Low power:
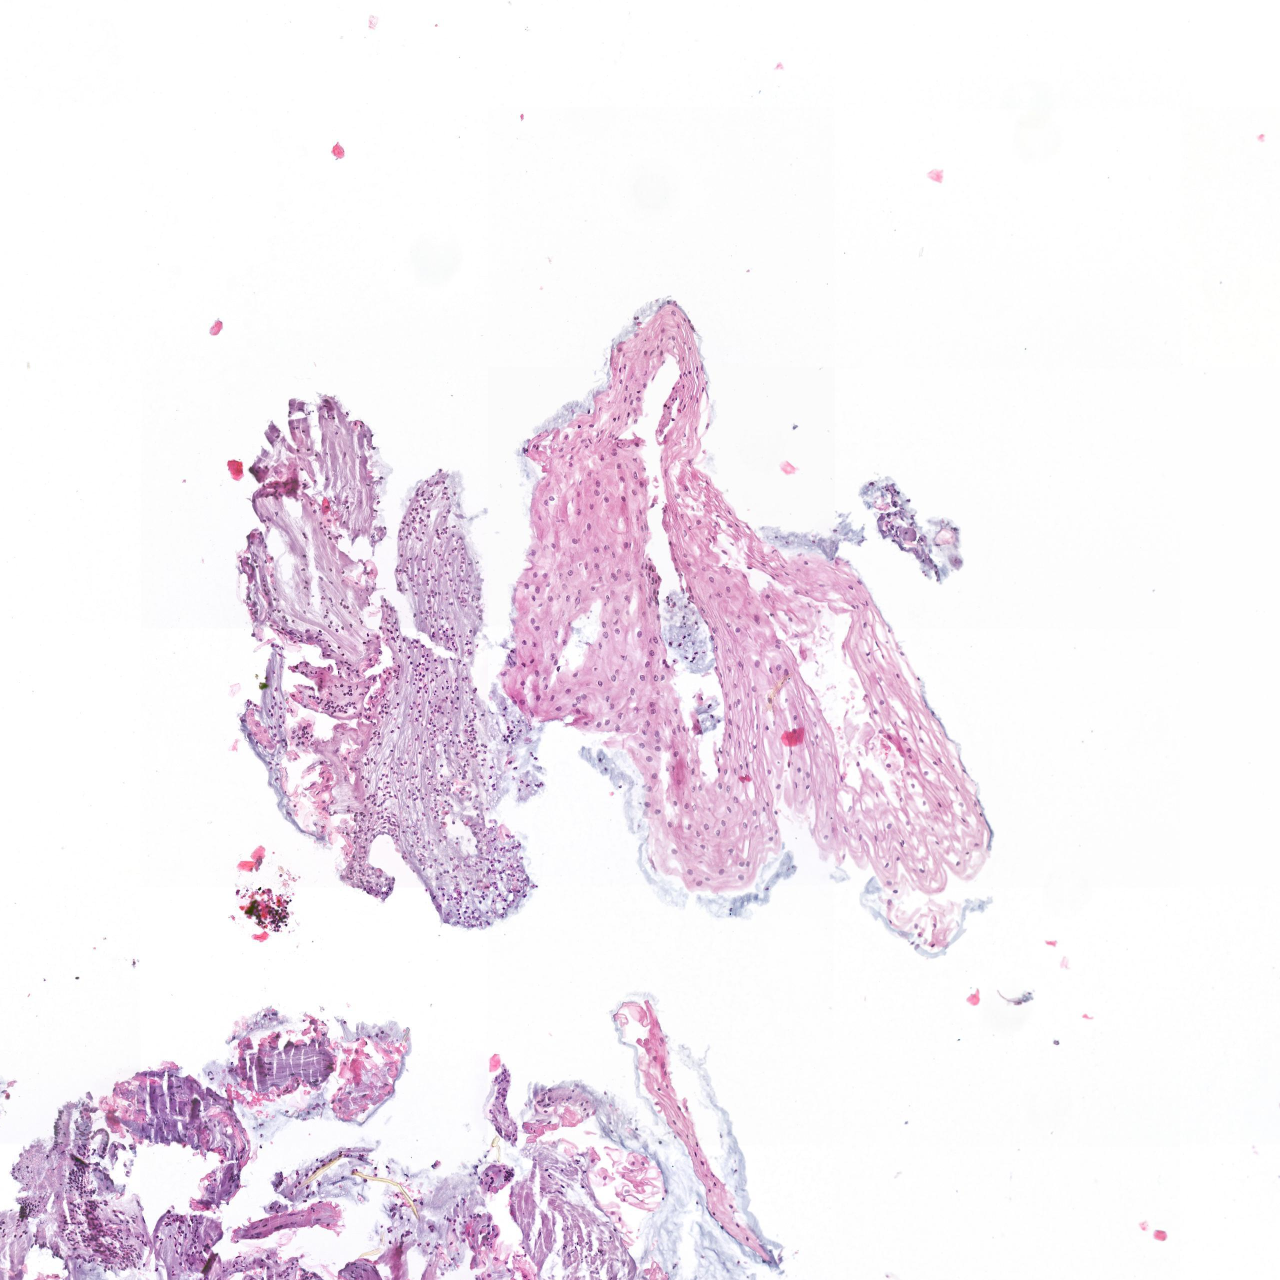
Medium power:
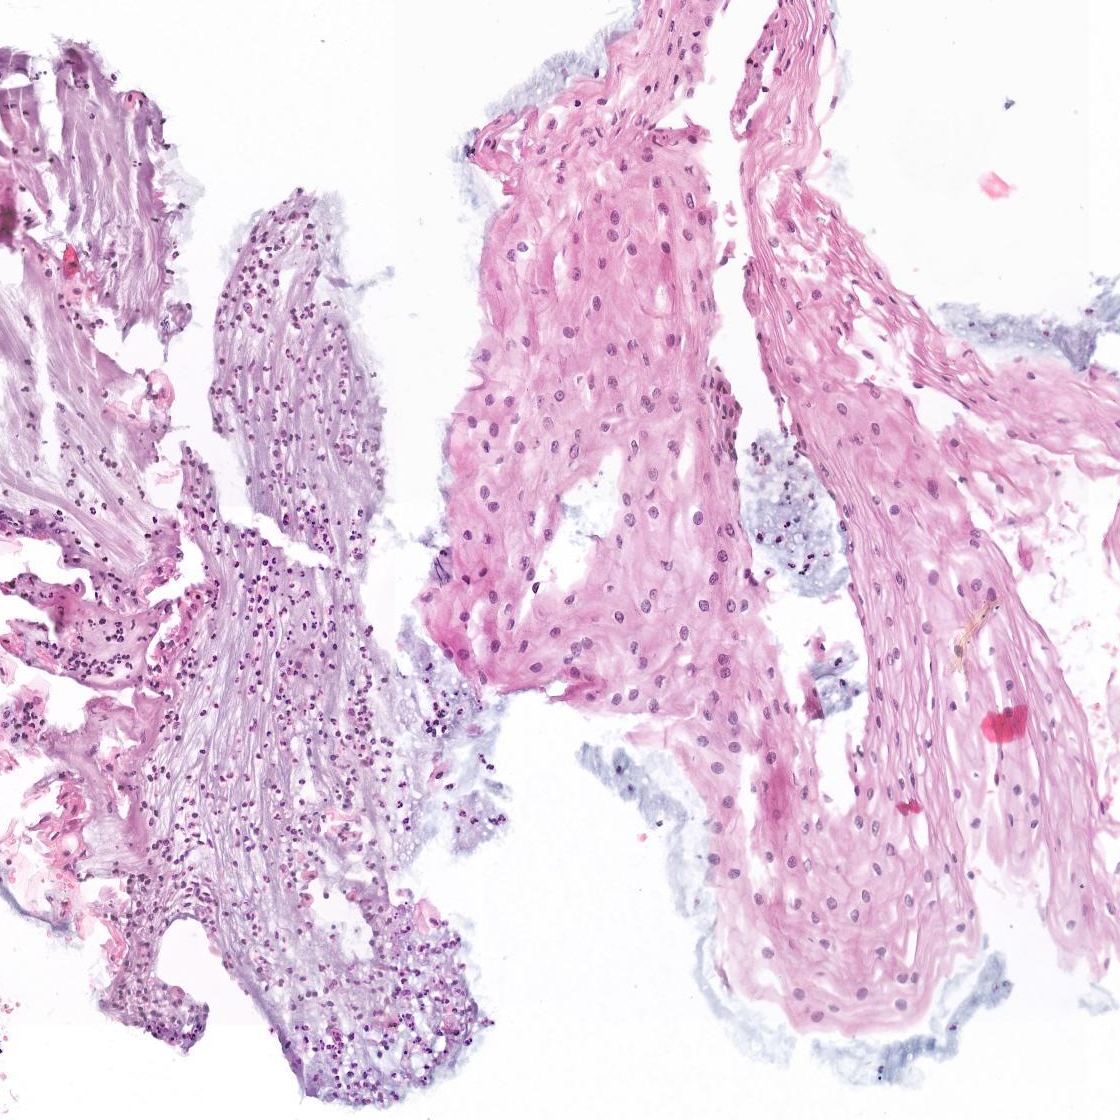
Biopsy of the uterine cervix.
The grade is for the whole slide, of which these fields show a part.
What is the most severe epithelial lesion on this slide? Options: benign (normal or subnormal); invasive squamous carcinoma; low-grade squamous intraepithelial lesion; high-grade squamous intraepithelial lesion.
Benign (normal or subnormal).